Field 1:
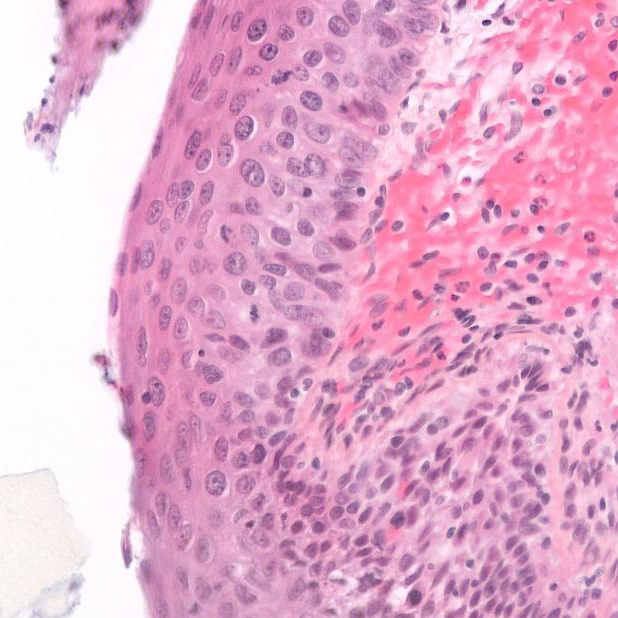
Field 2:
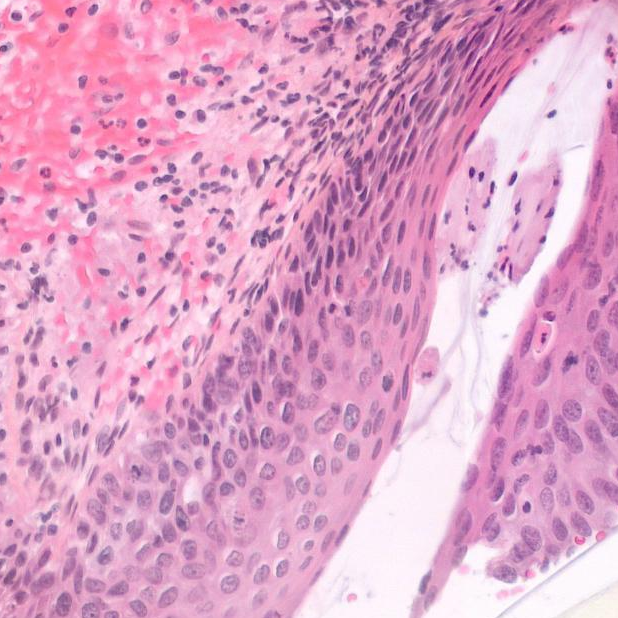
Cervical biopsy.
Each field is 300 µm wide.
Field 1: high-grade squamous intraepithelial lesion.
Field 2: high-grade squamous intraepithelial lesion.